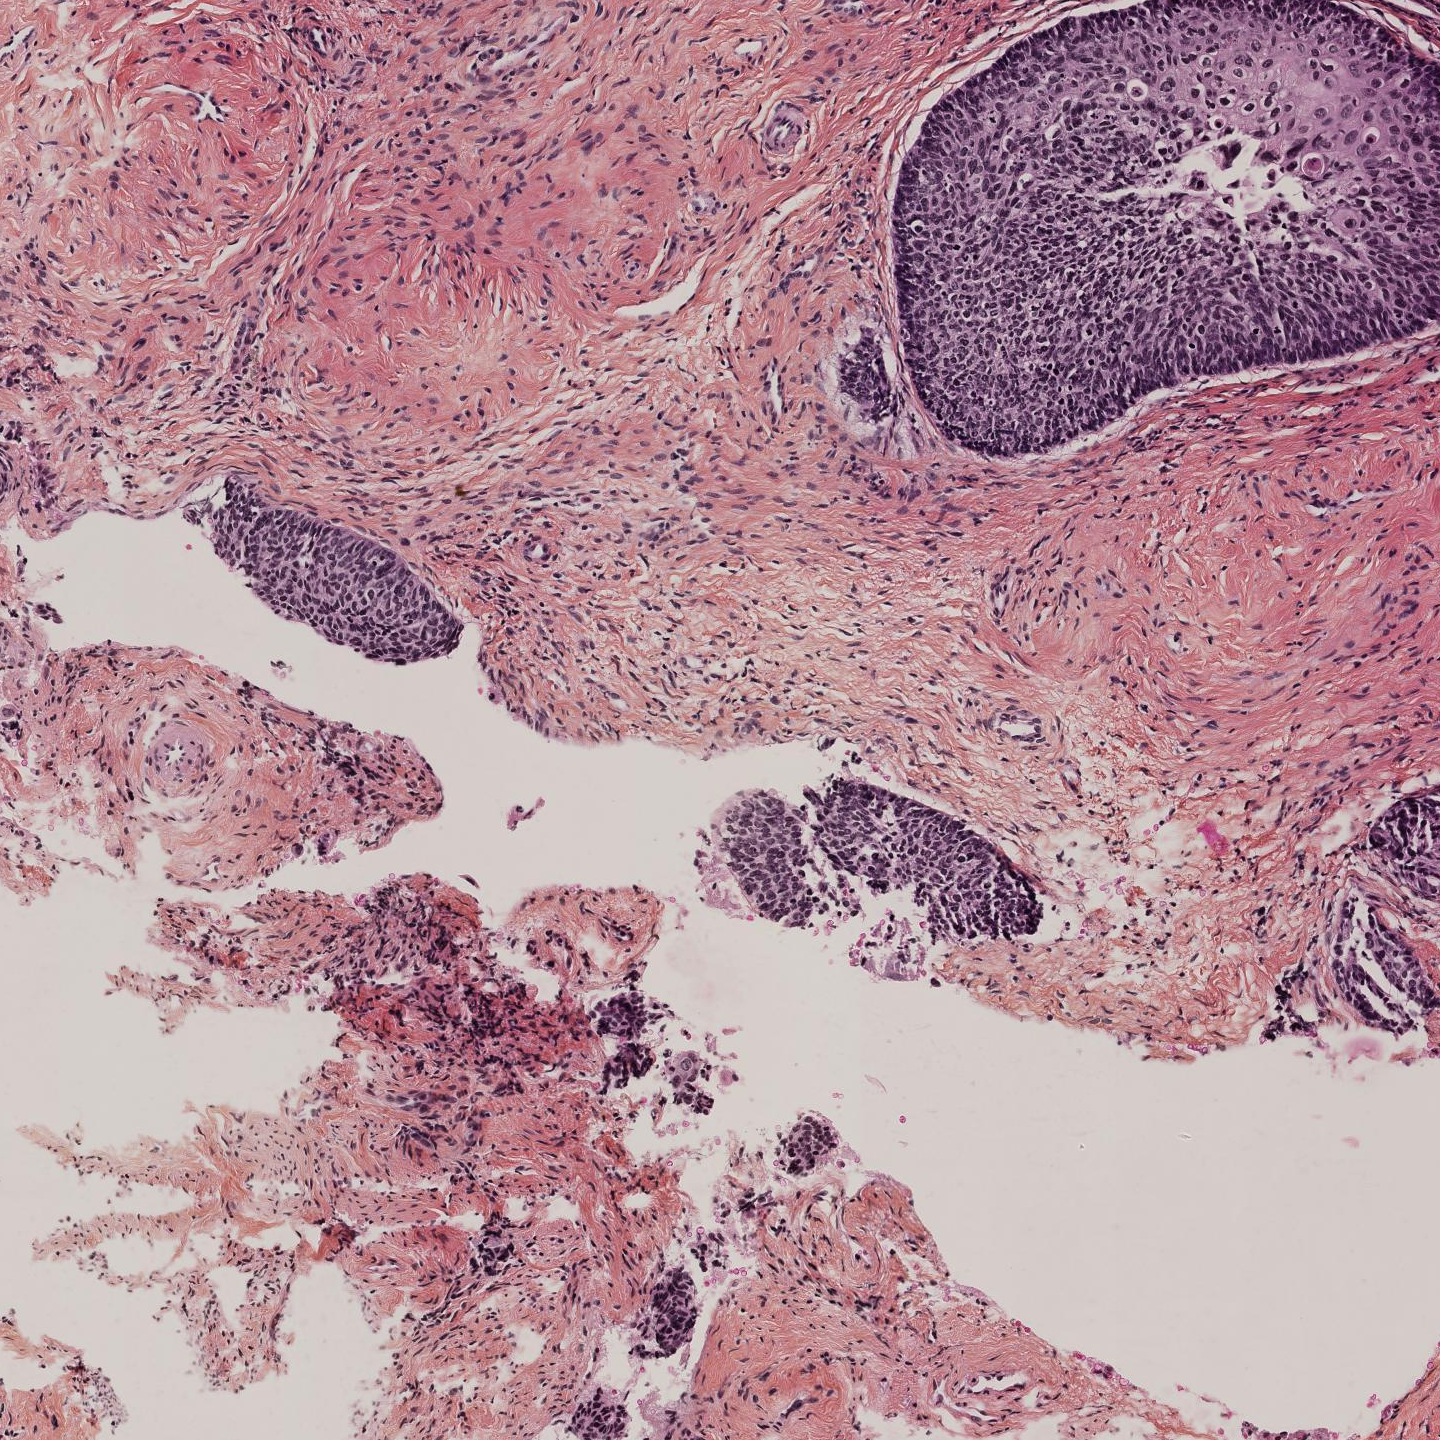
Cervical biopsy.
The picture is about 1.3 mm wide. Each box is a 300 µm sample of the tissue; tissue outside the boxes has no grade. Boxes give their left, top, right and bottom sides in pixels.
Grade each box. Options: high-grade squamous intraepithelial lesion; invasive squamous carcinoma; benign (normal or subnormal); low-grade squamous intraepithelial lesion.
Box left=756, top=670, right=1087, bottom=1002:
Invasive squamous carcinoma.
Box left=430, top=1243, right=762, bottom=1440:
Invasive squamous carcinoma.
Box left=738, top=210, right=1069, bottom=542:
Invasive squamous carcinoma.